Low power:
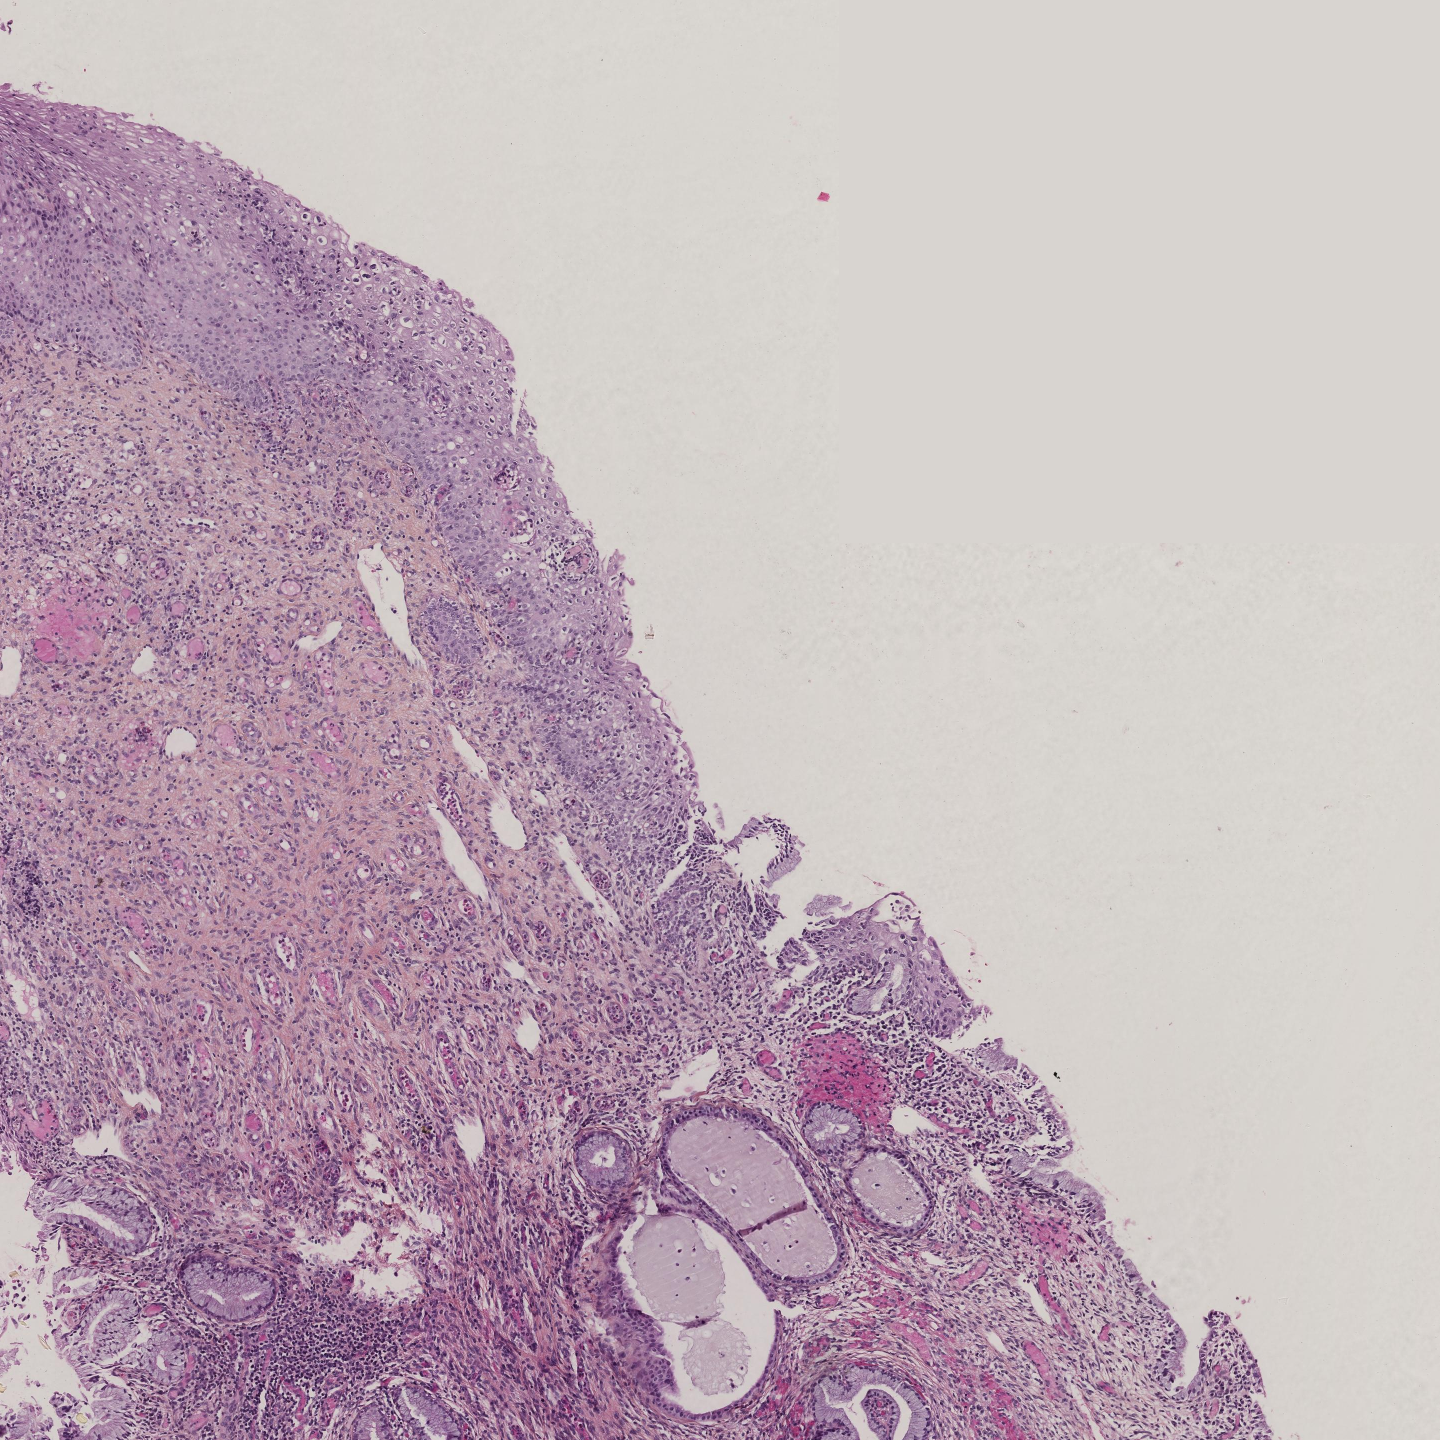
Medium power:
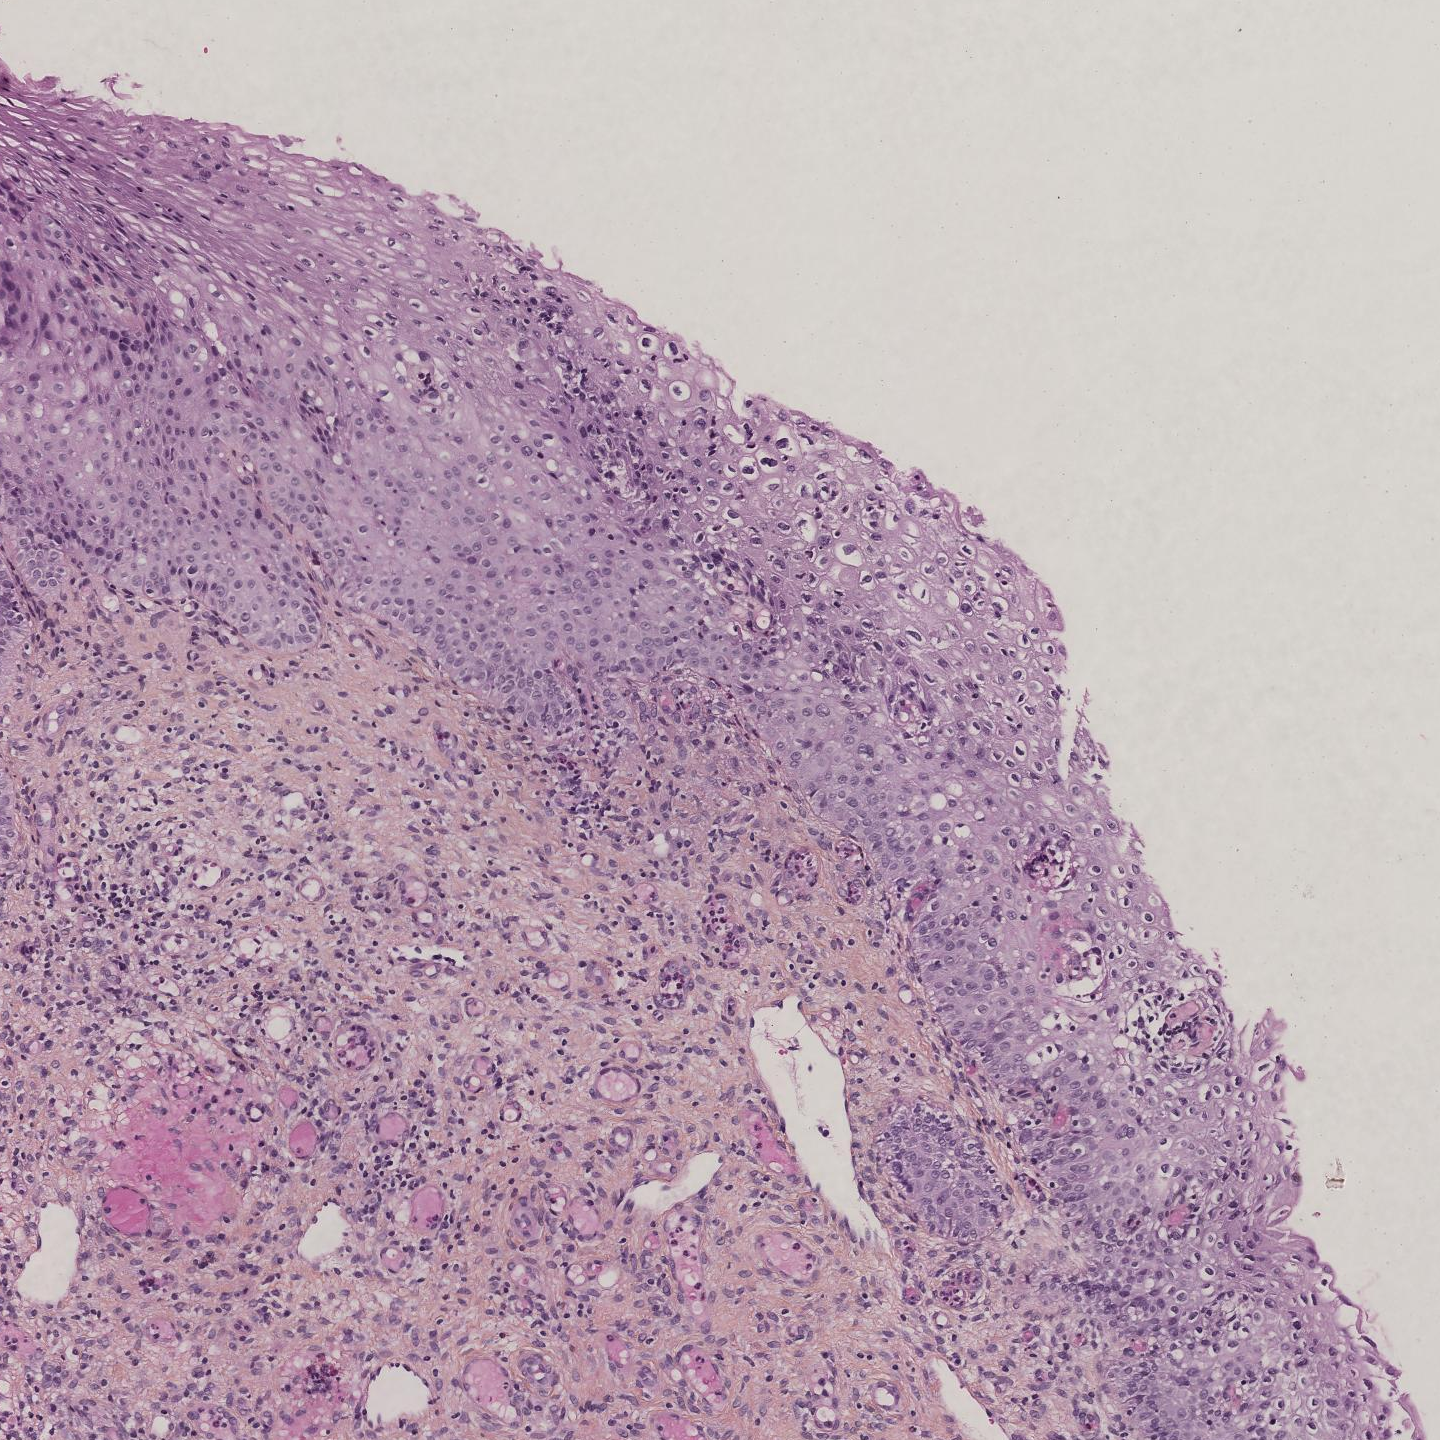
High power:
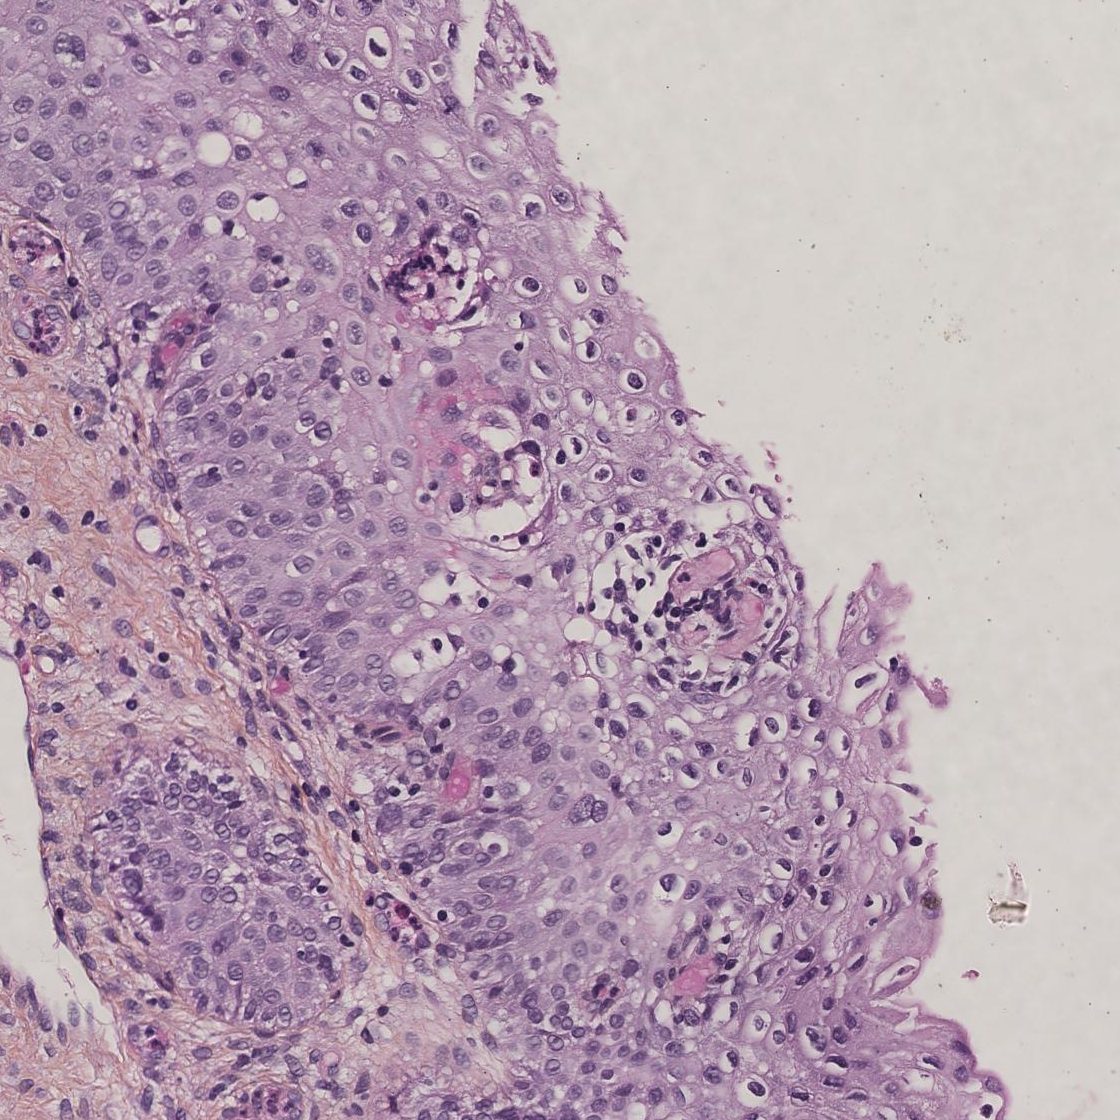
Cervical biopsy.
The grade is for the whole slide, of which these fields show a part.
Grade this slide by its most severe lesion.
LSIL (low-grade squamous intraepithelial lesion).